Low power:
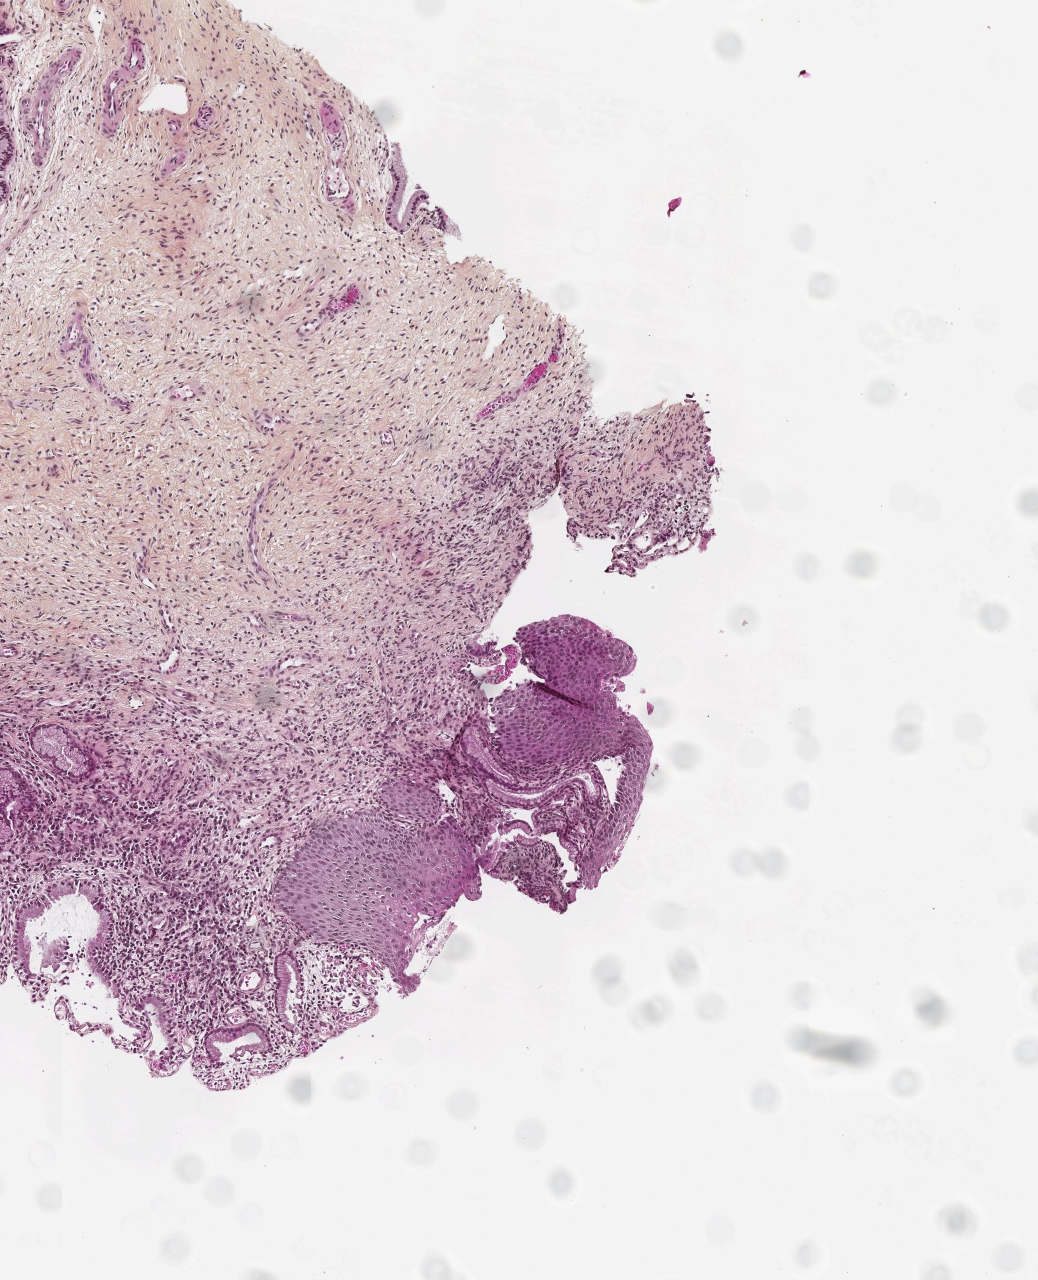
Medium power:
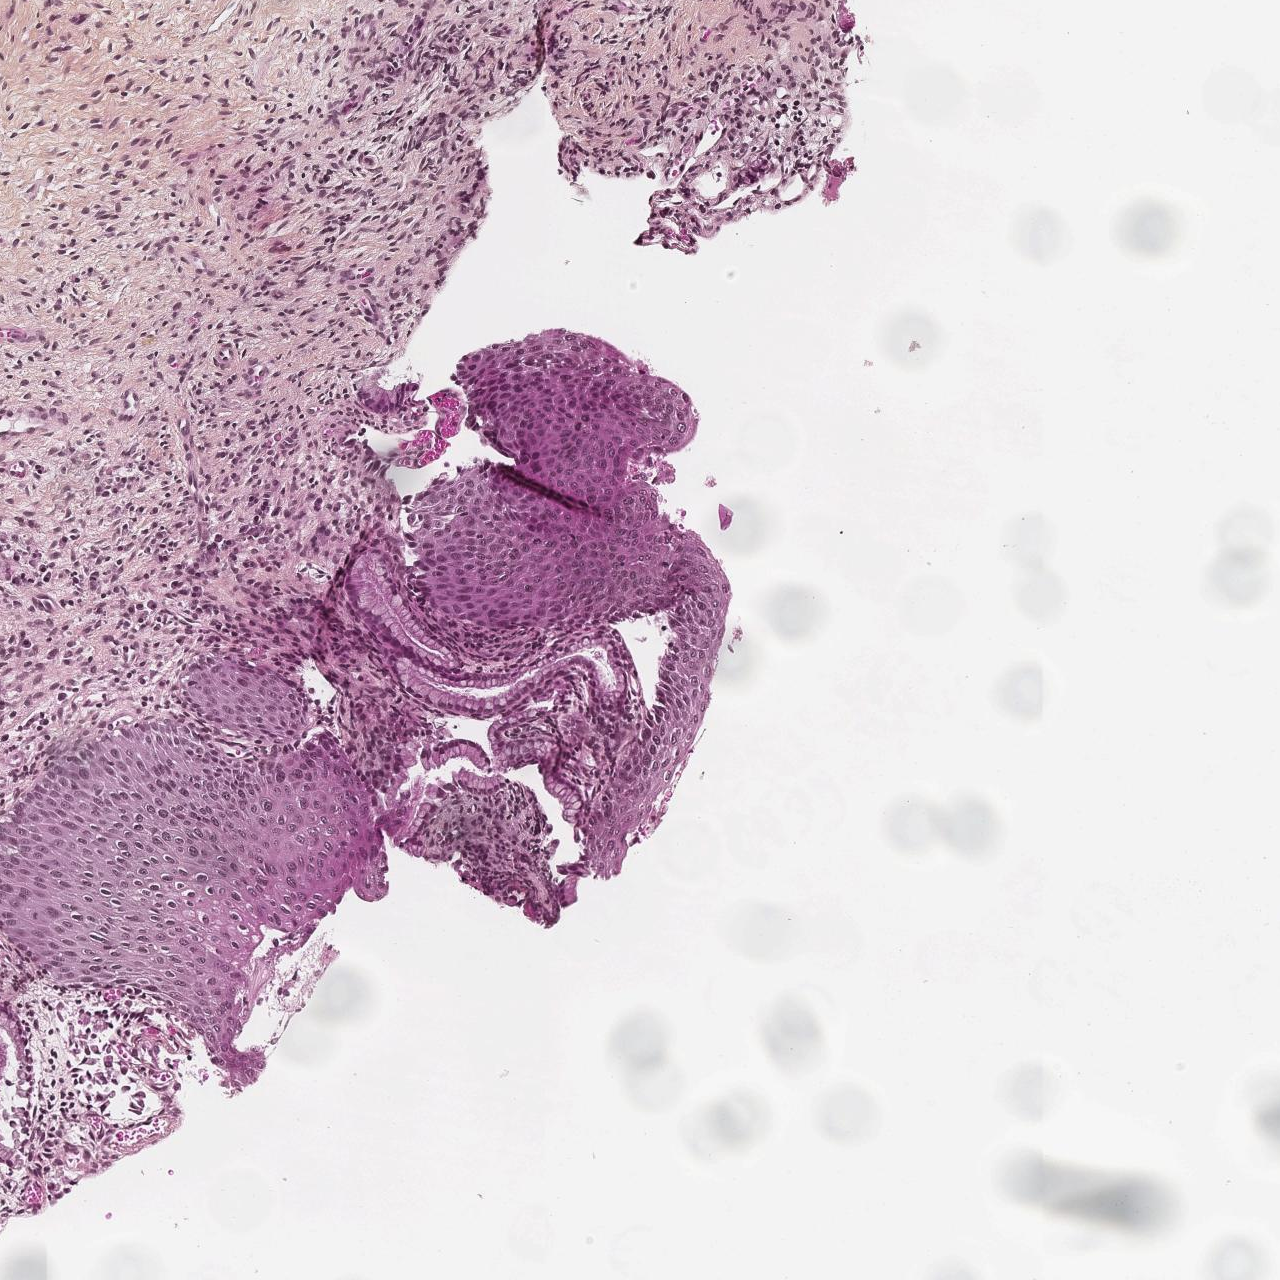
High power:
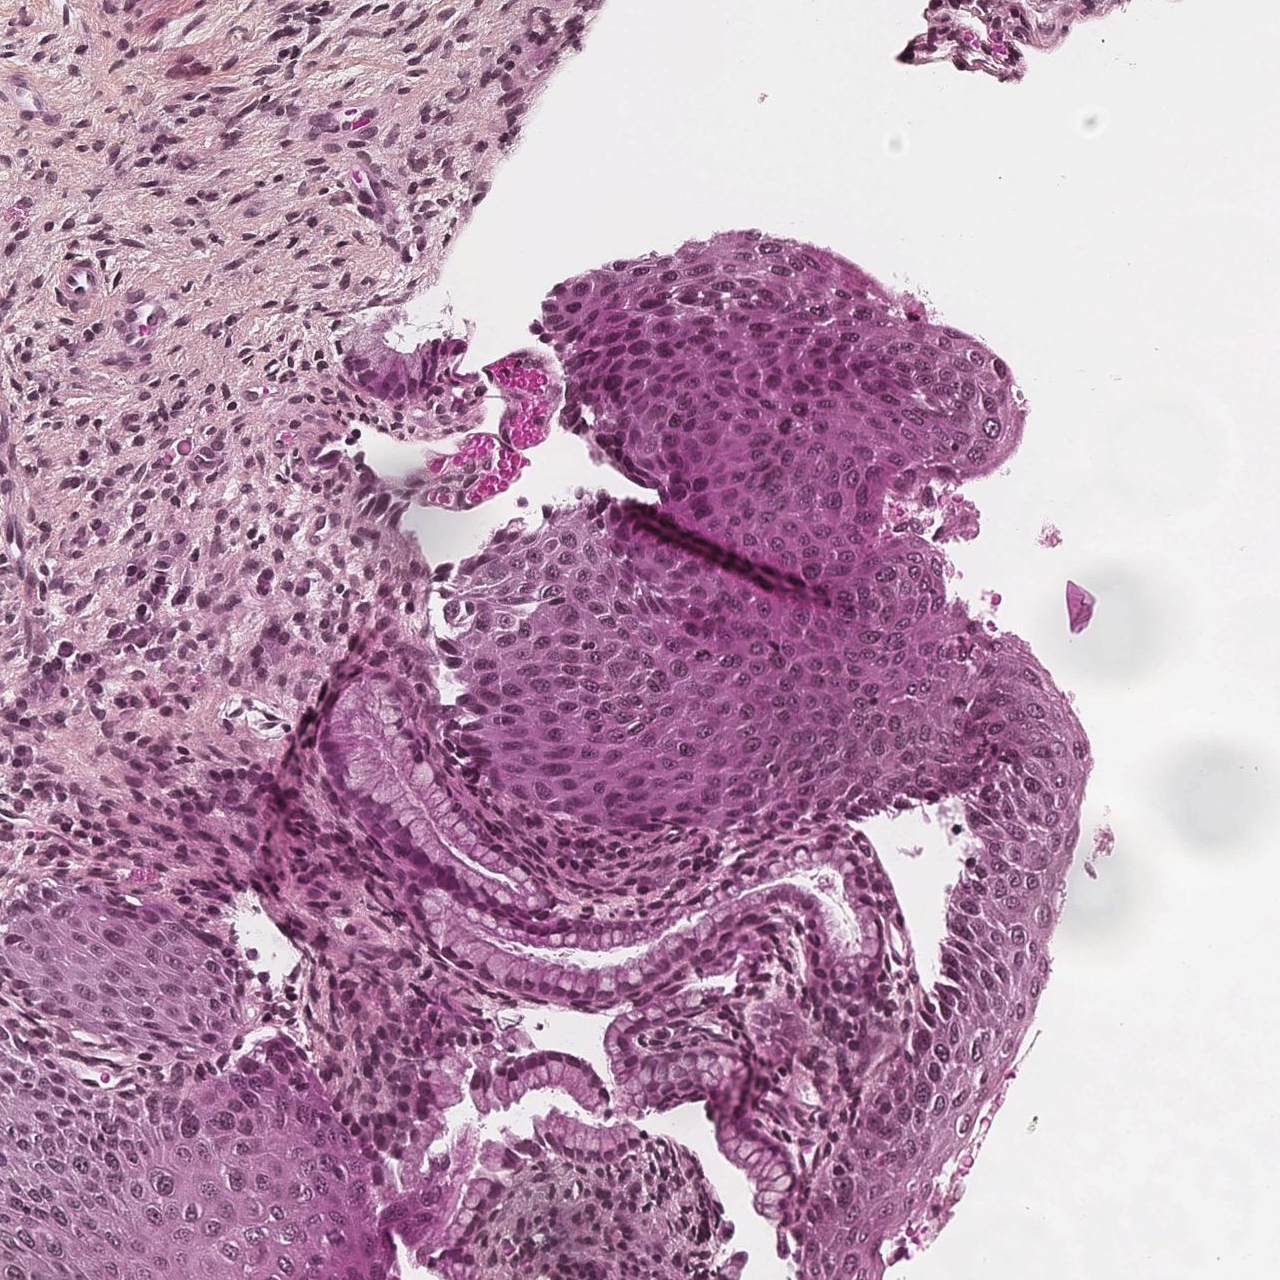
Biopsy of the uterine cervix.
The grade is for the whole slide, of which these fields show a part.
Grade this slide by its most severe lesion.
Most severe finding on the slide: high-grade squamous intraepithelial lesion.